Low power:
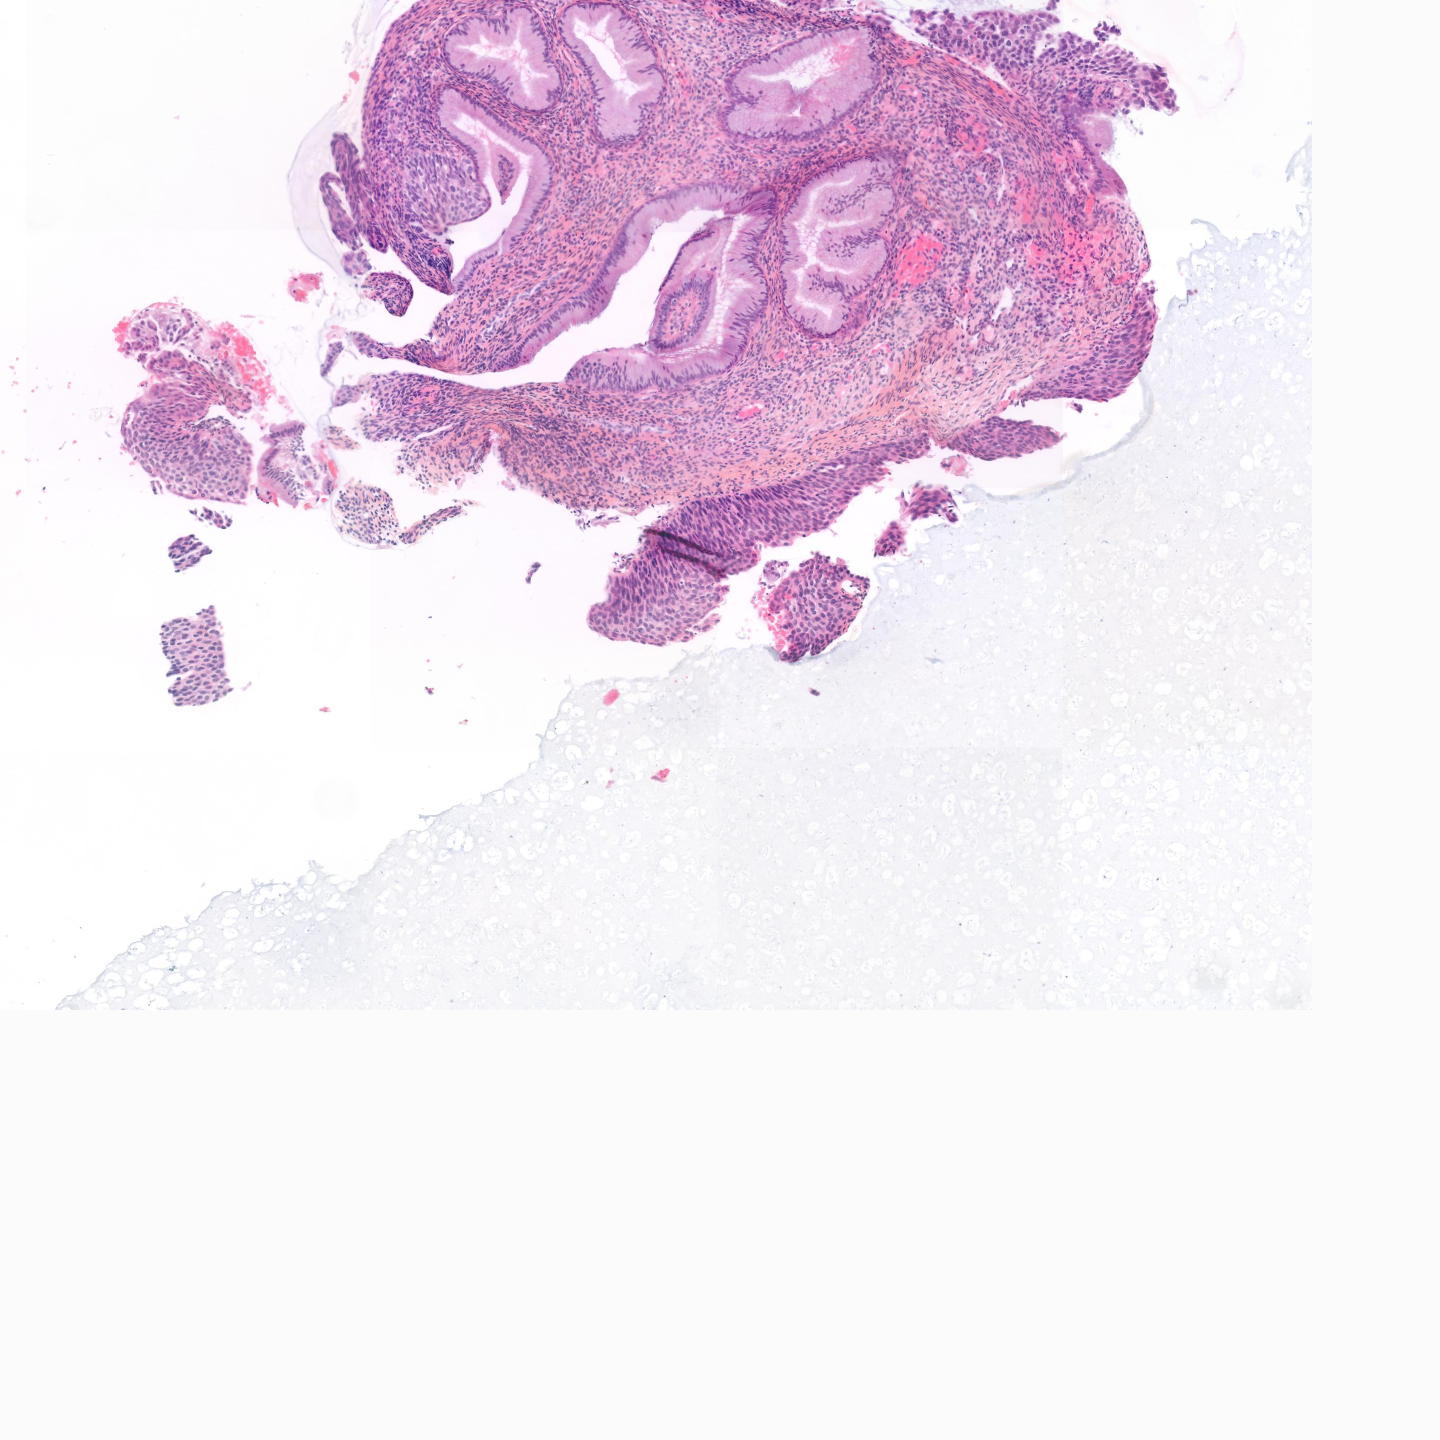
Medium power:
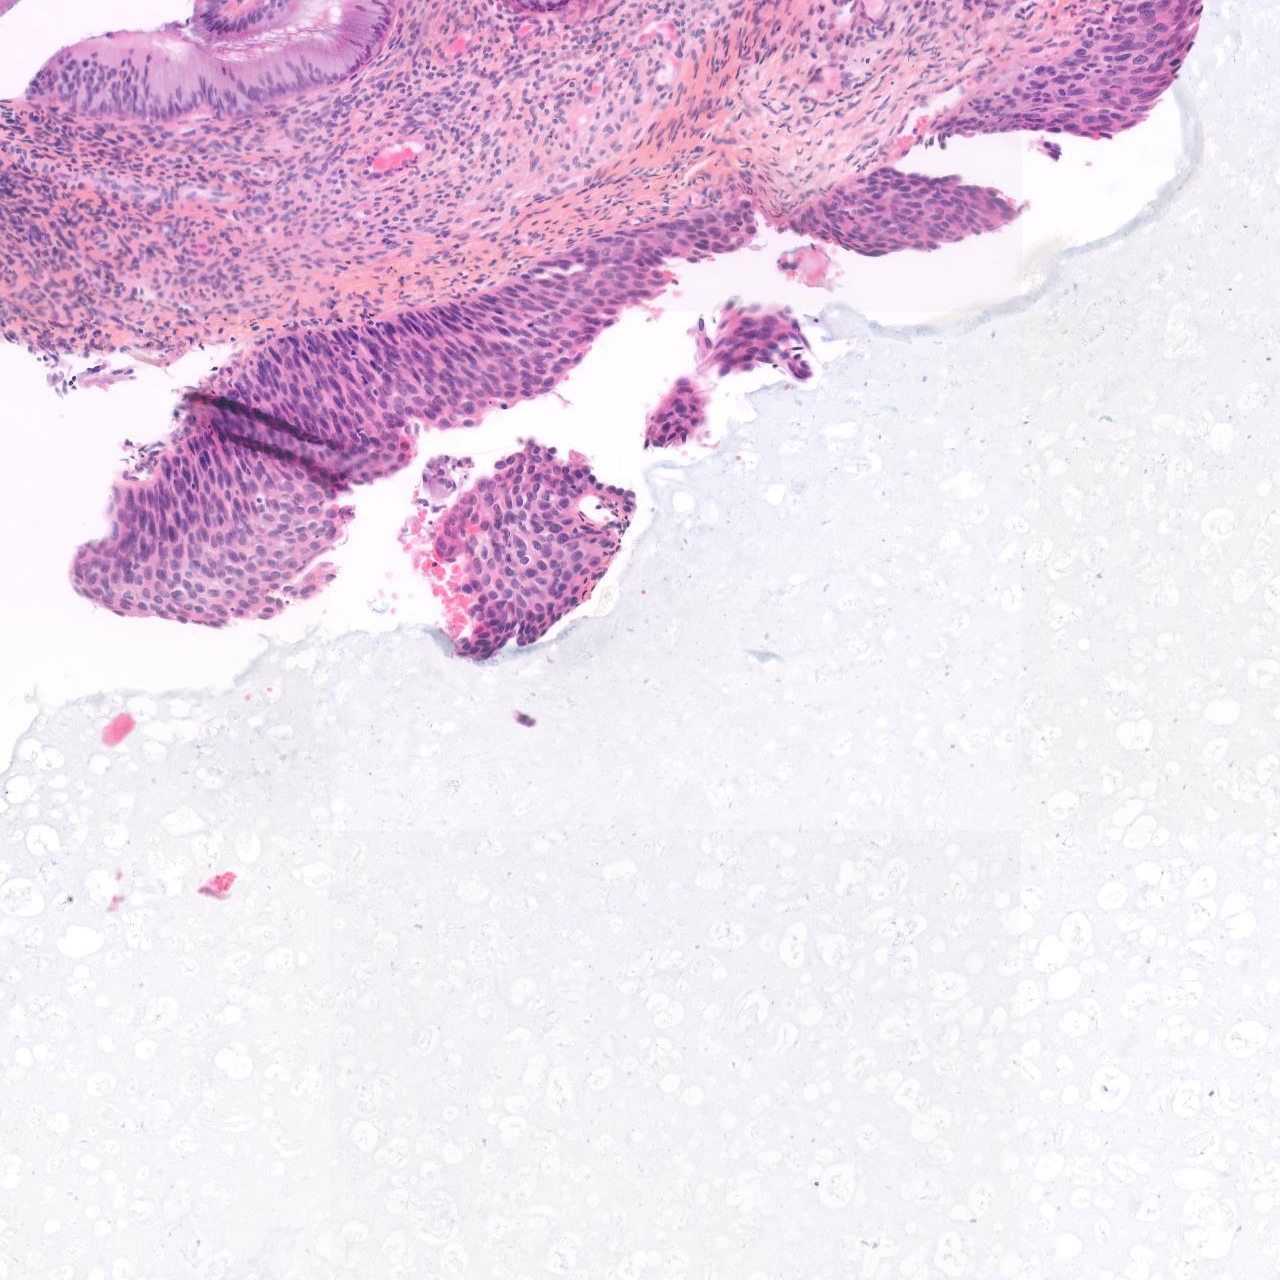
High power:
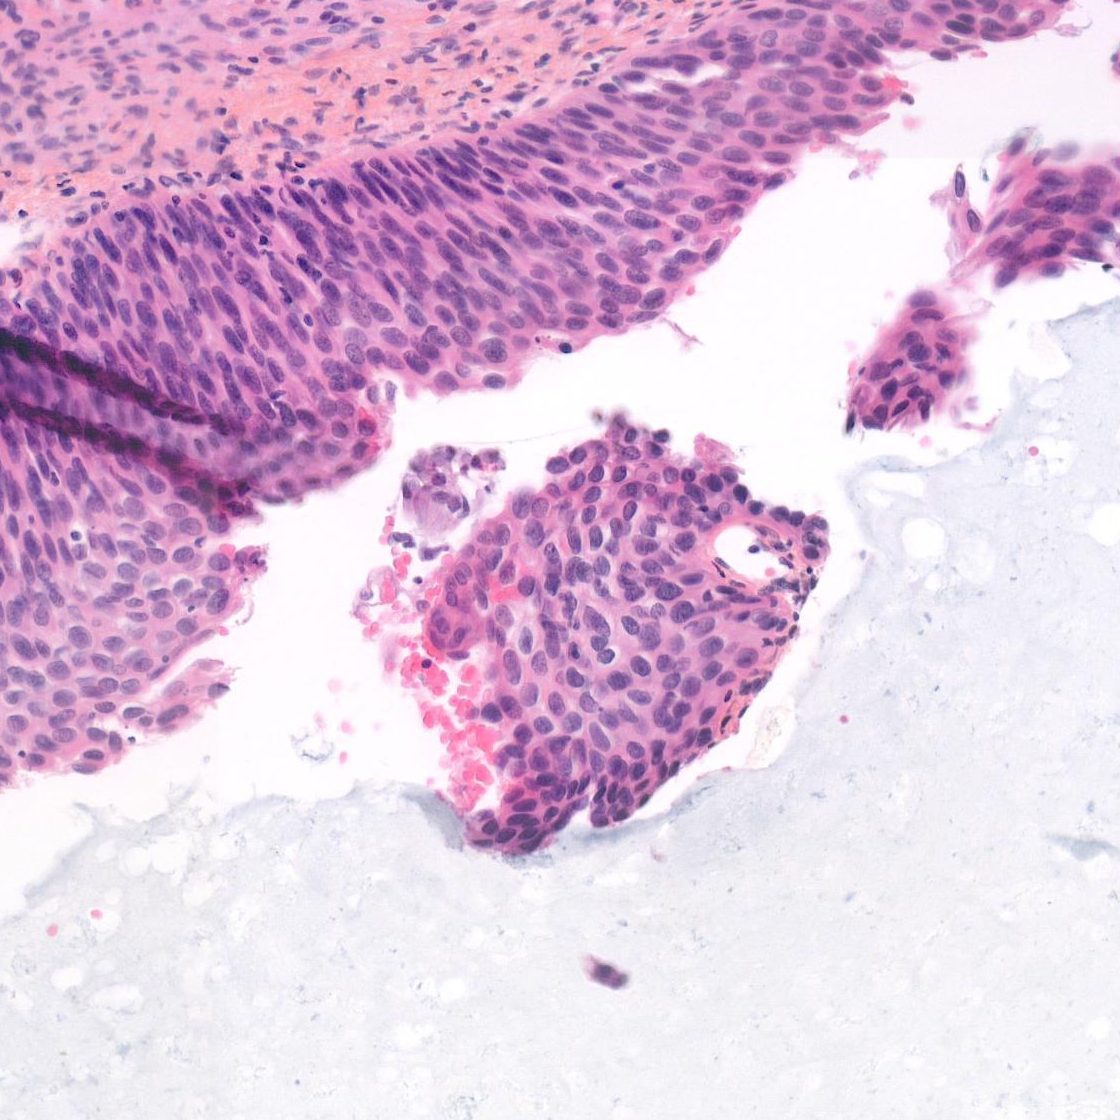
Biopsy of the uterine cervix.
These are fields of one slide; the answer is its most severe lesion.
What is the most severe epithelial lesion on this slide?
Slide grade: high-grade squamous intraepithelial lesion.